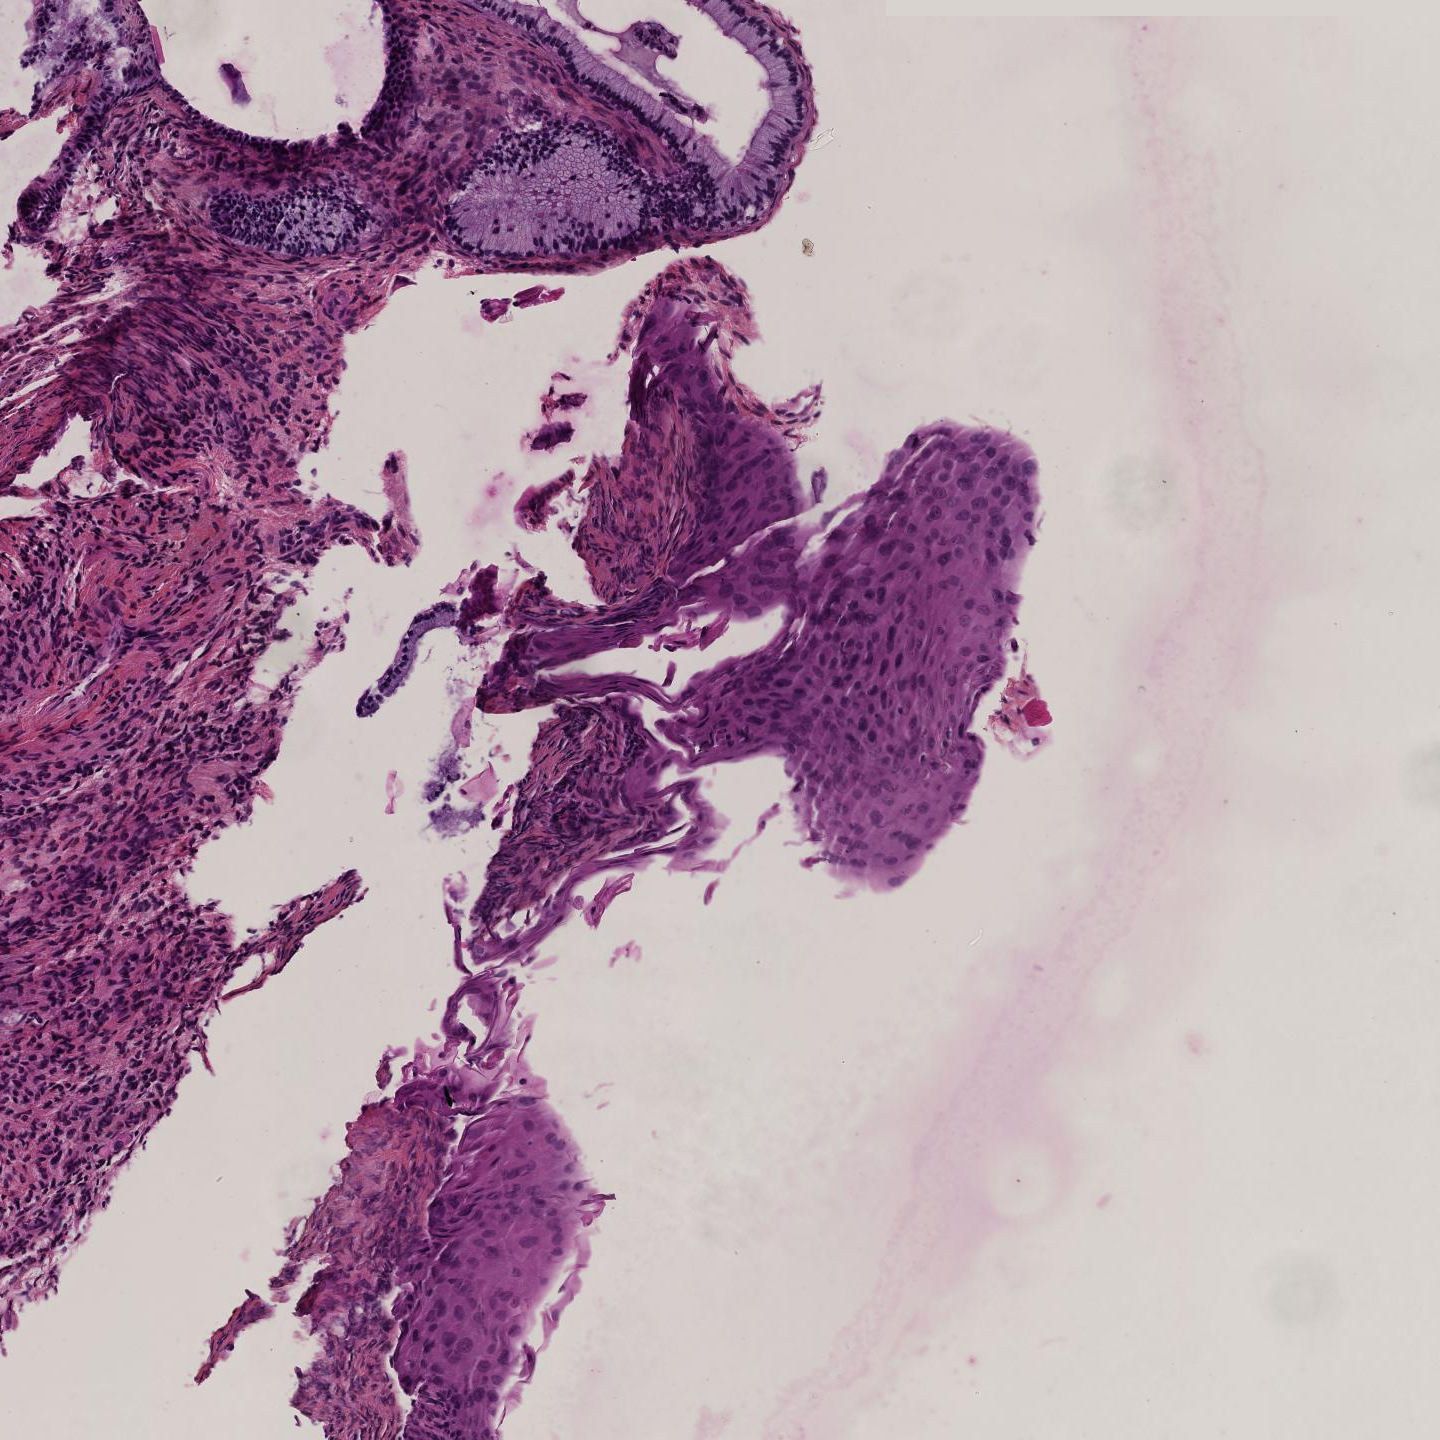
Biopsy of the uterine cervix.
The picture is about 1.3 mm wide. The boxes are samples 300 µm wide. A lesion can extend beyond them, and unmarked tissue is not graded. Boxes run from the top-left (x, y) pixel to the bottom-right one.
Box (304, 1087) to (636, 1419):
High-grade squamous intraepithelial lesion.
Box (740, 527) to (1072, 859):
High-grade squamous intraepithelial lesion.